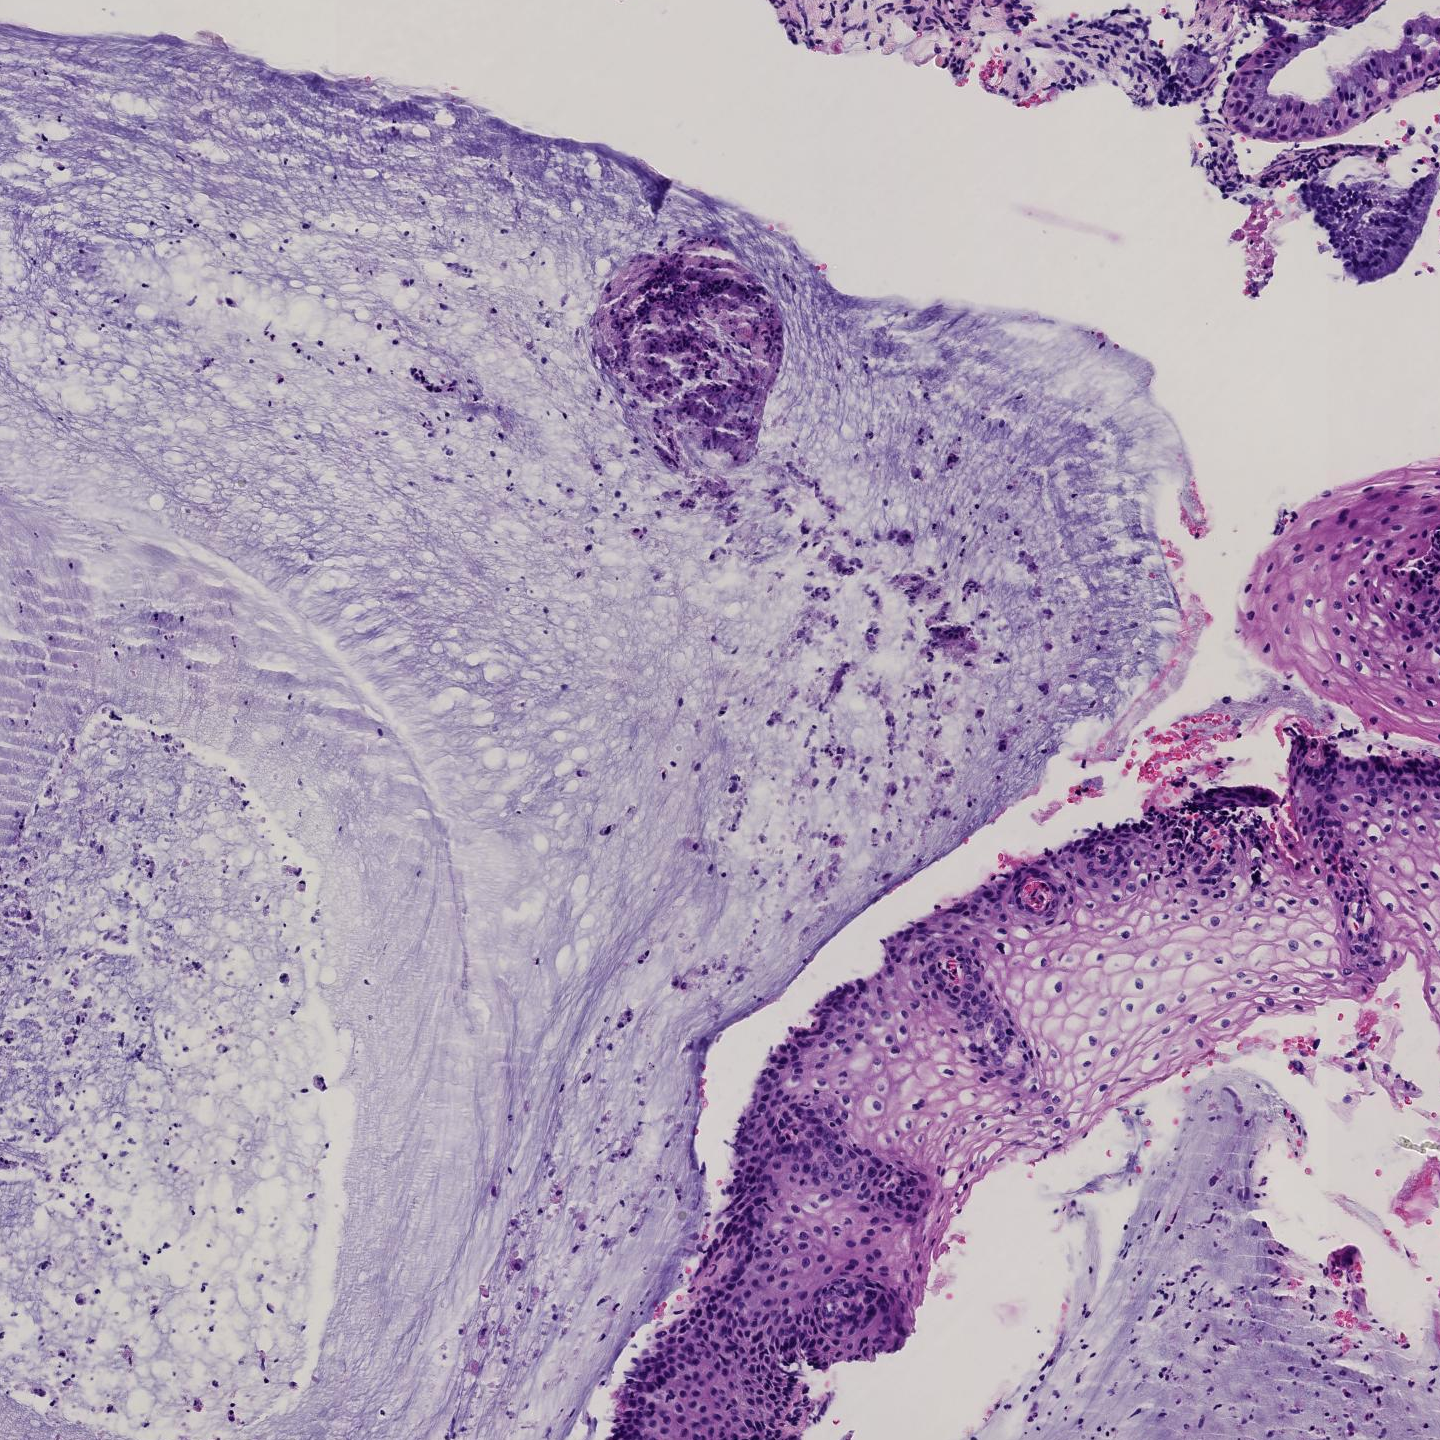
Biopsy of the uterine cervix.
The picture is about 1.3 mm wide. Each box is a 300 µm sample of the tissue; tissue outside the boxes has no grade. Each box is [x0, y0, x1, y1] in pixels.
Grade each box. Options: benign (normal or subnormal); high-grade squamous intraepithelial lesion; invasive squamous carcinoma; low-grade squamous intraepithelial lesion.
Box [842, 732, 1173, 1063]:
Benign (normal or subnormal).